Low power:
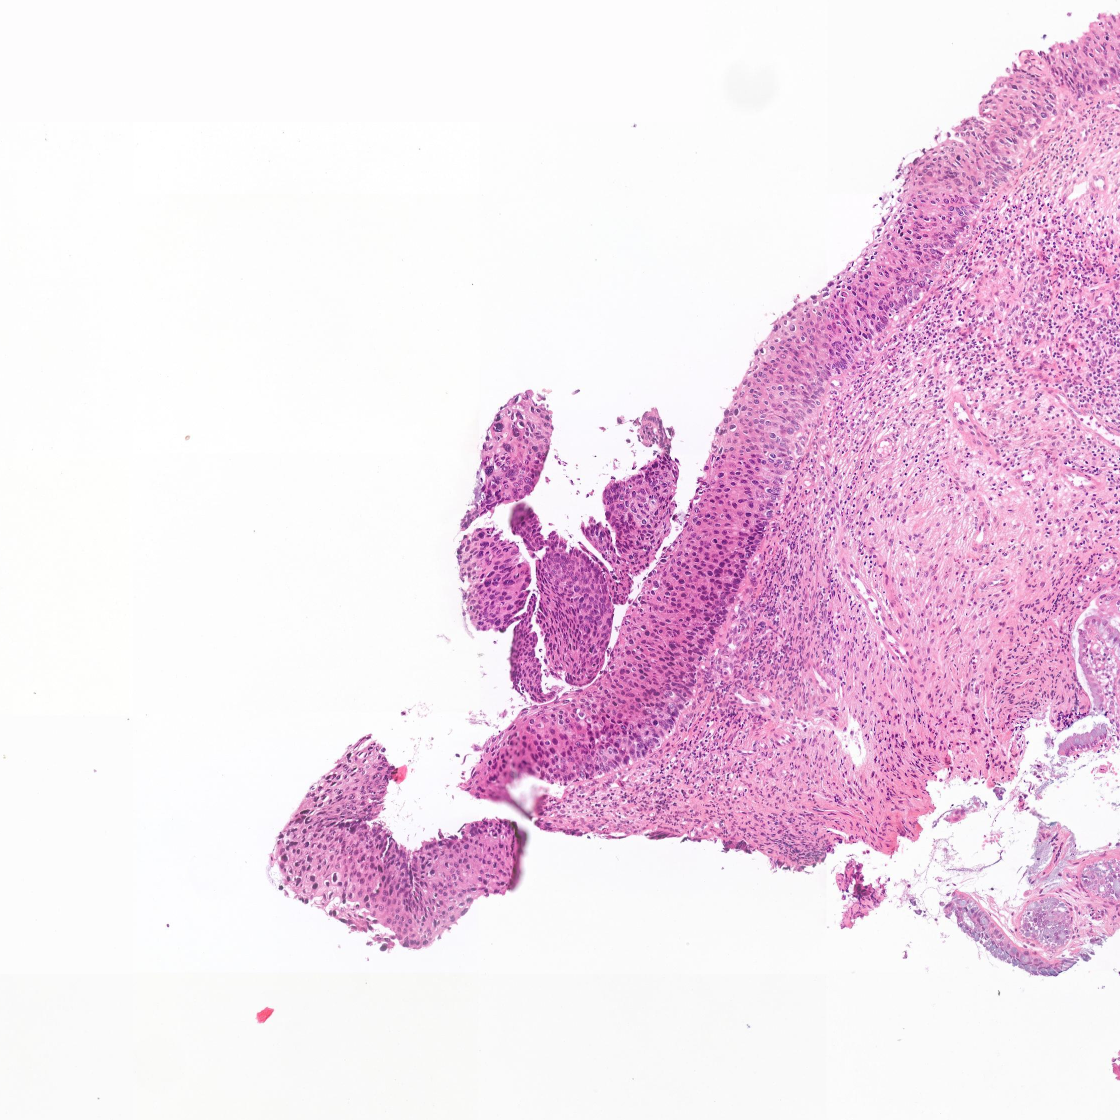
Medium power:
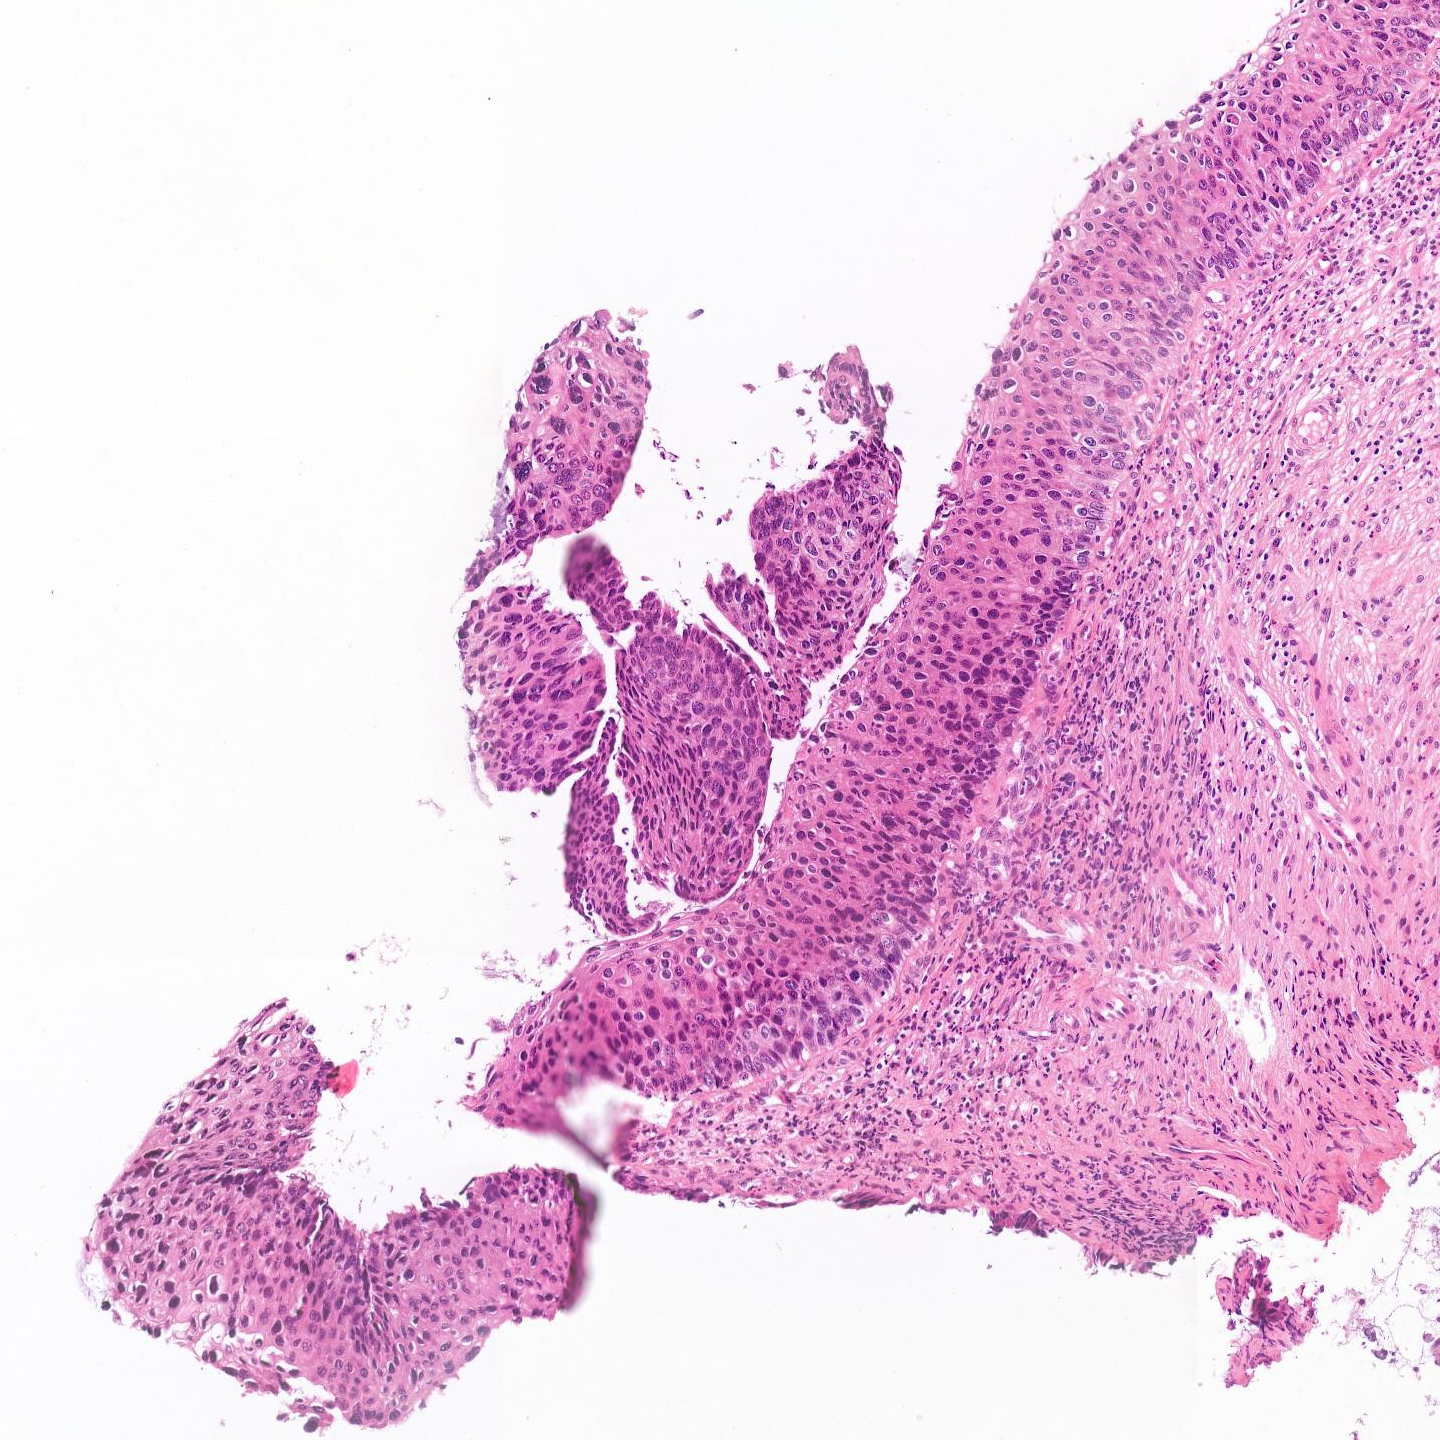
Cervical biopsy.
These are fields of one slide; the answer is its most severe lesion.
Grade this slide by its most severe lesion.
Most severe finding on the slide: high-grade squamous intraepithelial lesion.